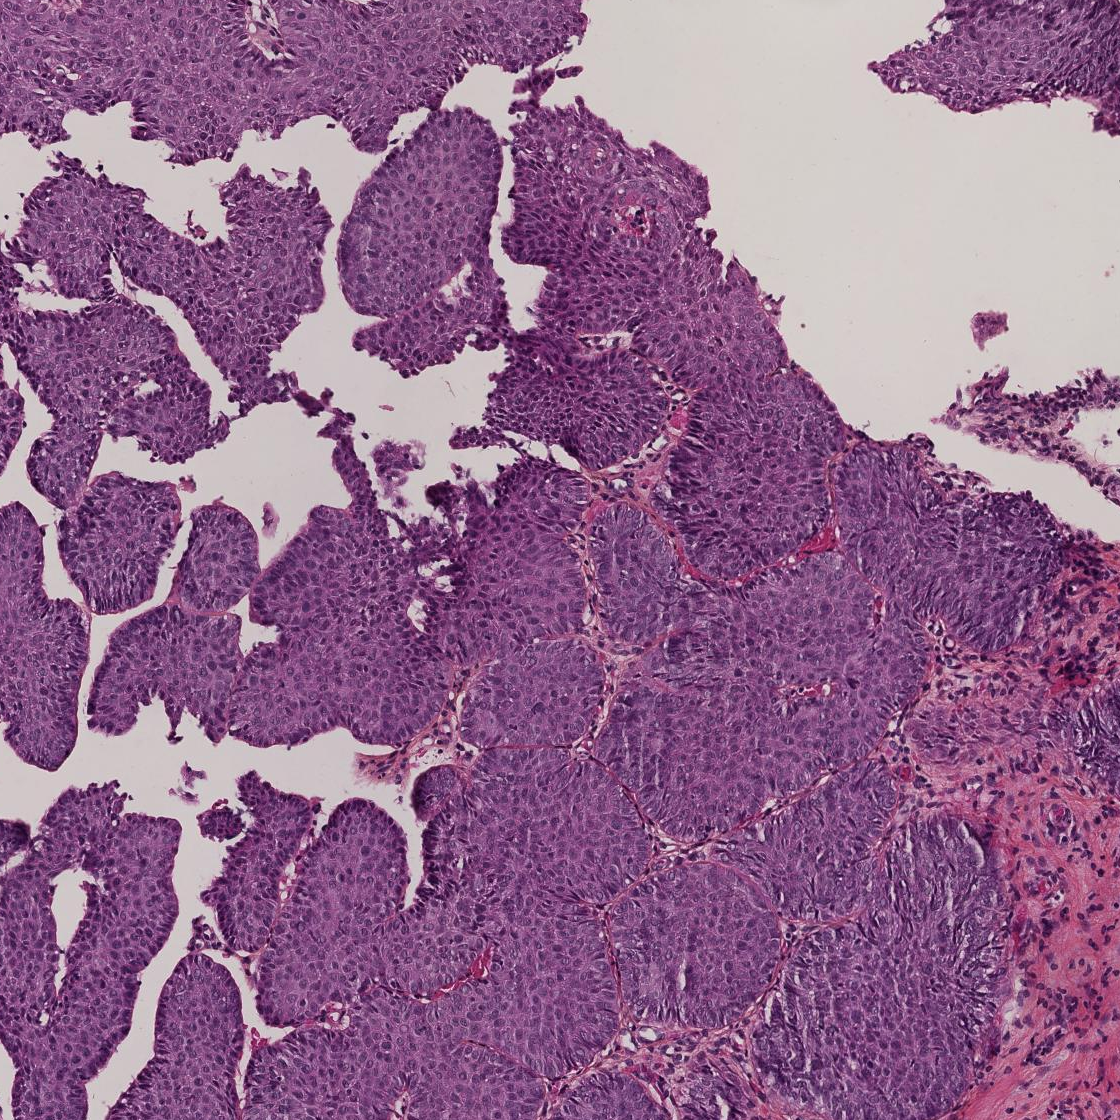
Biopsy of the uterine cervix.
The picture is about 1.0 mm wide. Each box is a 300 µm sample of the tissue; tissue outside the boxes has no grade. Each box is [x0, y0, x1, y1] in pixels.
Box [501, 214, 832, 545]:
HSIL (high-grade squamous intraepithelial lesion).
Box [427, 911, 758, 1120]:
HSIL (high-grade squamous intraepithelial lesion).
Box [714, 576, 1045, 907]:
HSIL (high-grade squamous intraepithelial lesion).